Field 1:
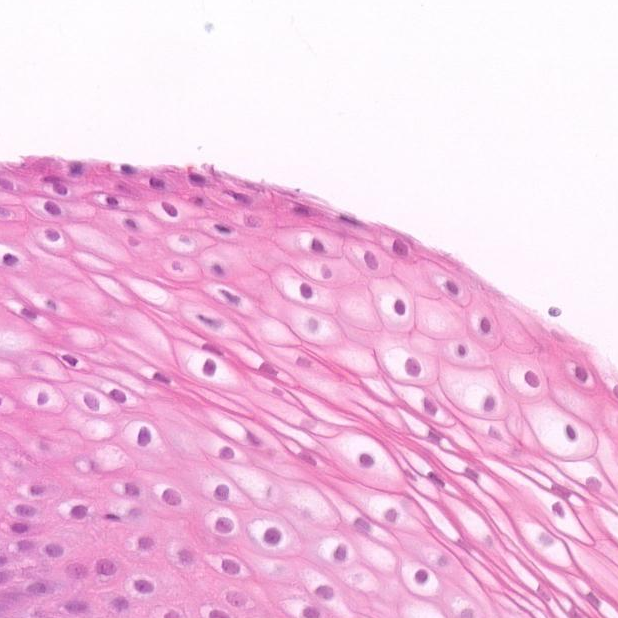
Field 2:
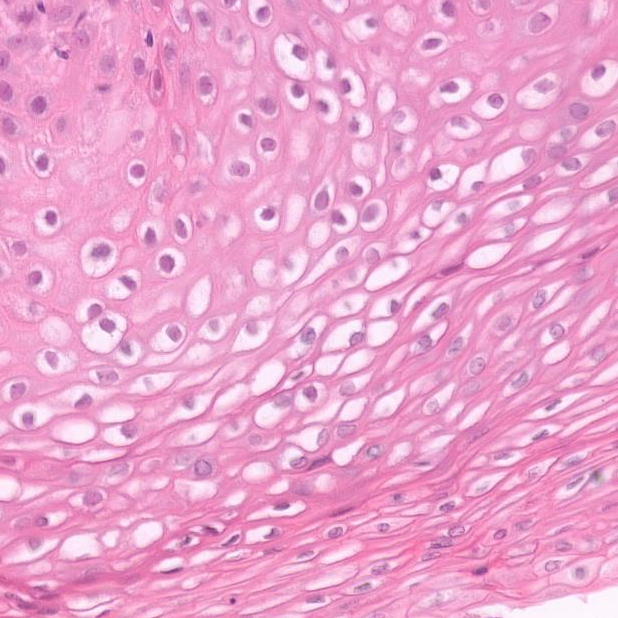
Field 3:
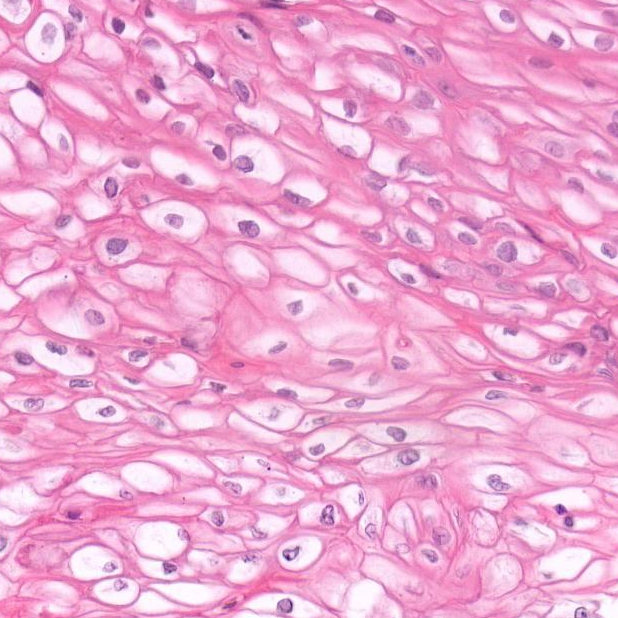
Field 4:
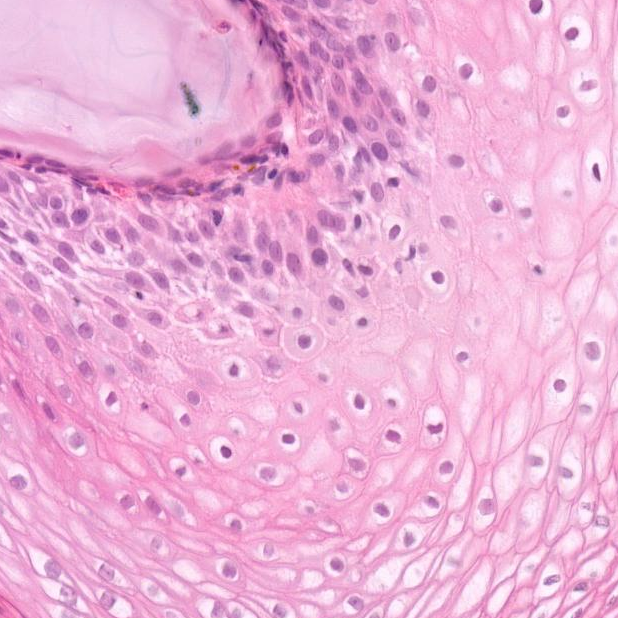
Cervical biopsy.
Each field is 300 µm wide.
Field 1: benign (normal or subnormal).
Field 2: low-grade squamous intraepithelial lesion.
Field 3: low-grade squamous intraepithelial lesion.
Field 4: benign (normal or subnormal).